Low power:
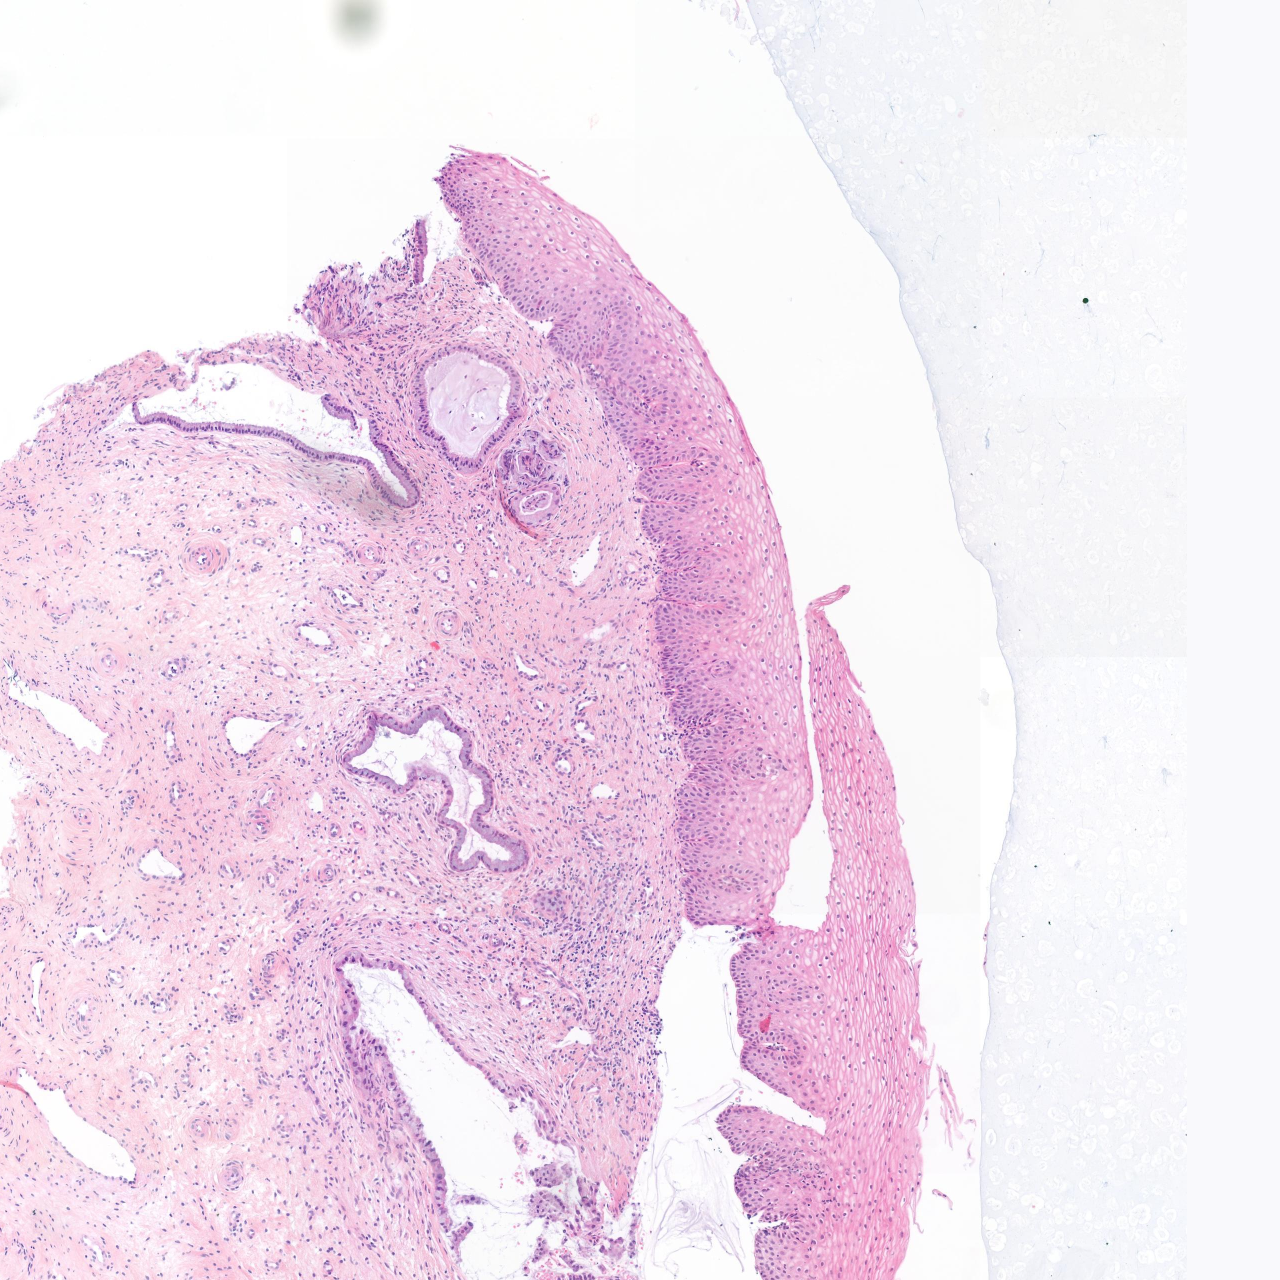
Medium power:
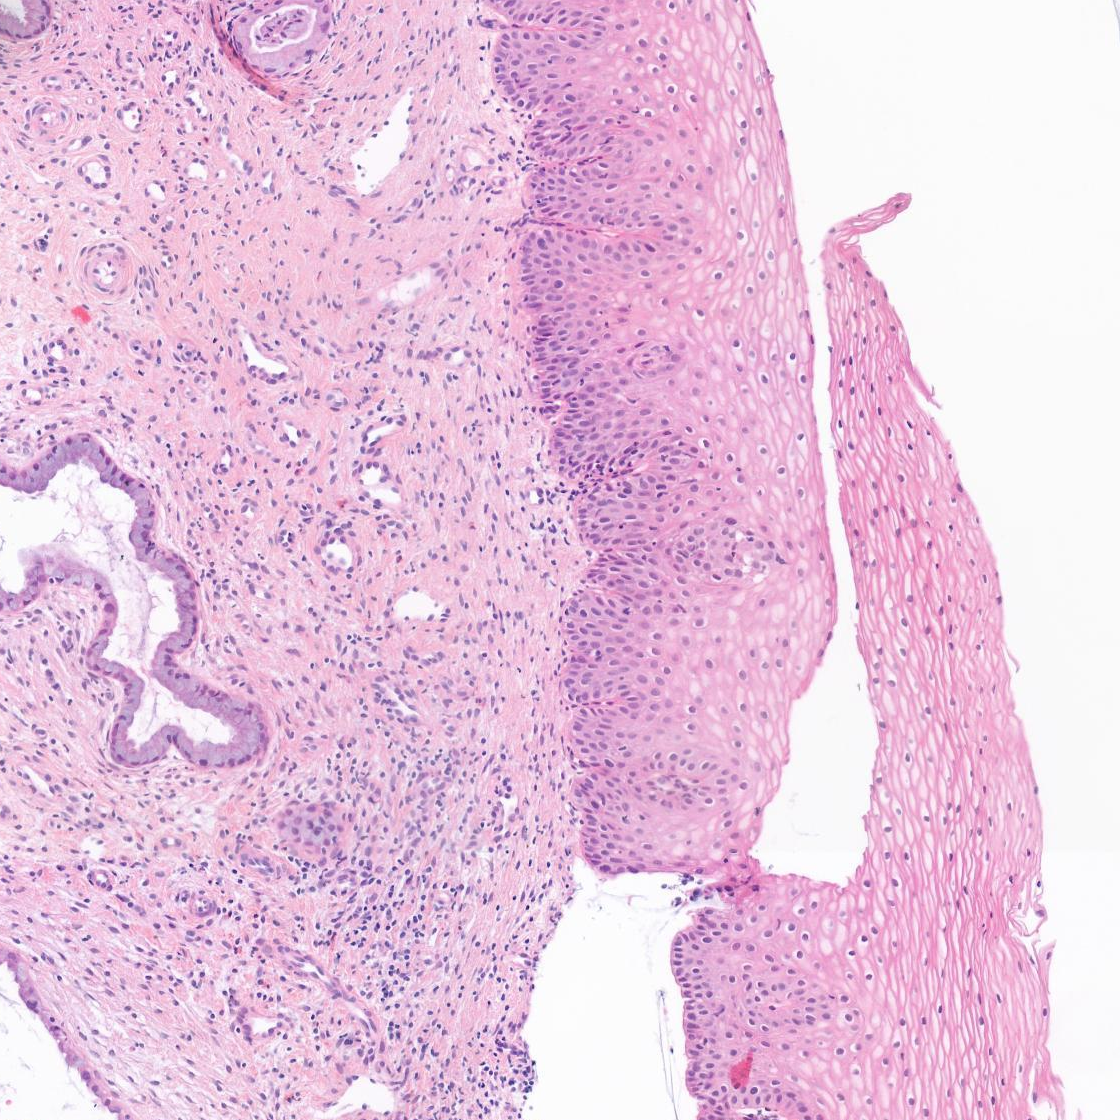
Biopsy of the uterine cervix.
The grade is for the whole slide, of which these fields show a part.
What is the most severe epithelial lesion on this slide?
Most severe finding on the slide: benign.